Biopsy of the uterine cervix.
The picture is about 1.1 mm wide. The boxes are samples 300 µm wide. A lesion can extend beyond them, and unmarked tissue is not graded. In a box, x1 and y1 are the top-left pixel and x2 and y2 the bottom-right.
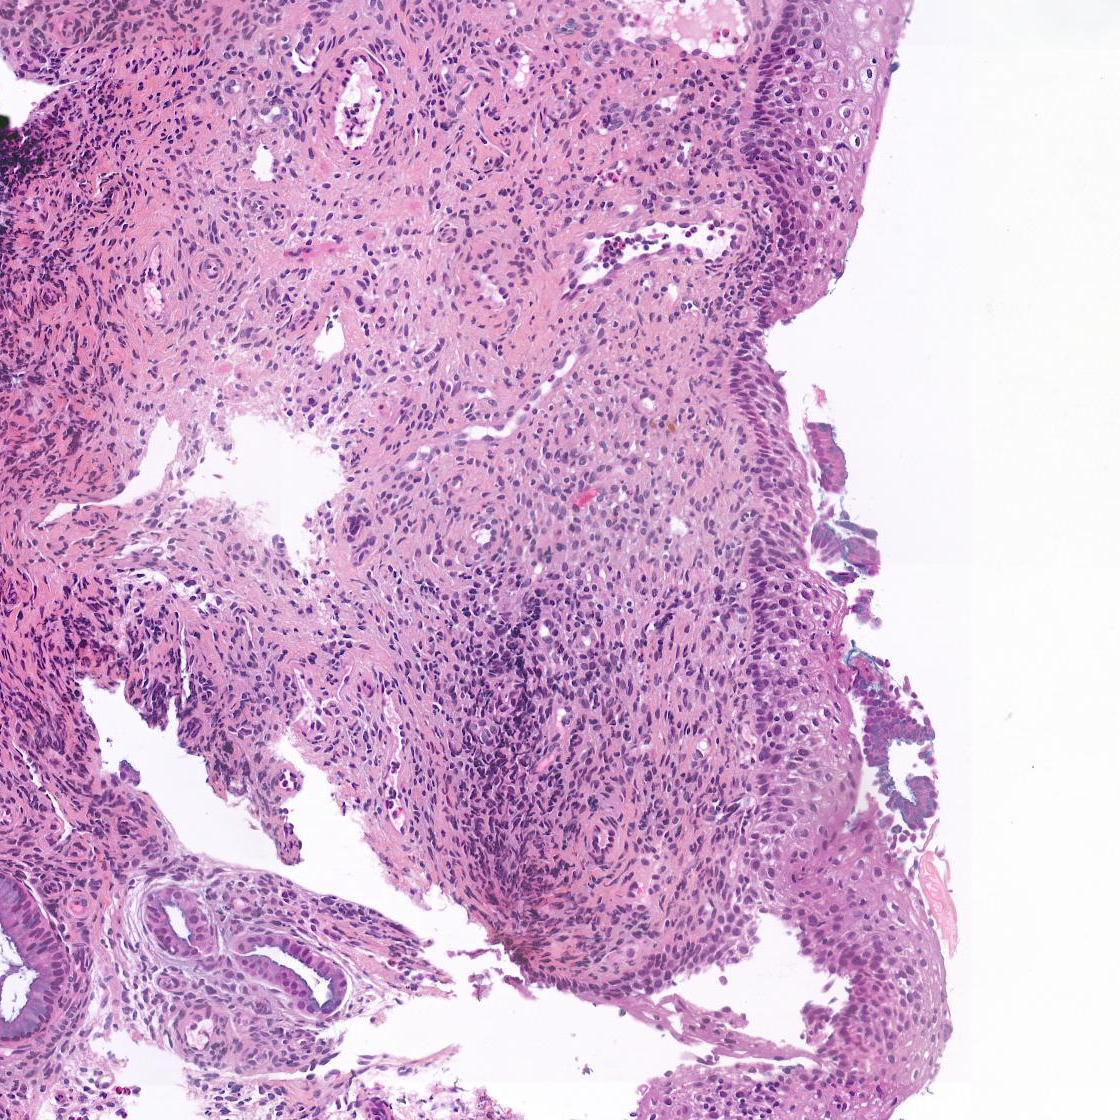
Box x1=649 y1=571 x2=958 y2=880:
Benign.